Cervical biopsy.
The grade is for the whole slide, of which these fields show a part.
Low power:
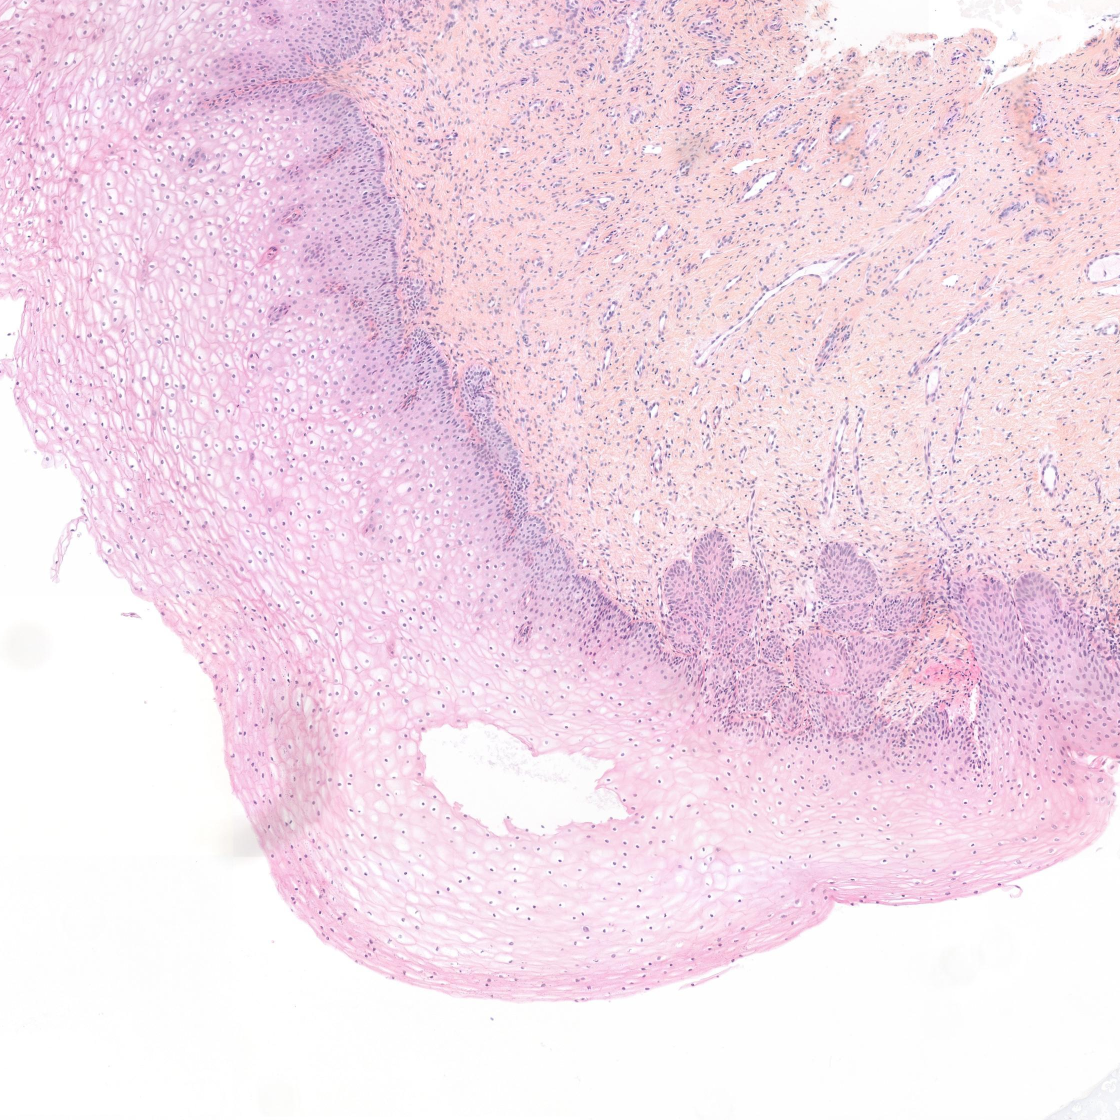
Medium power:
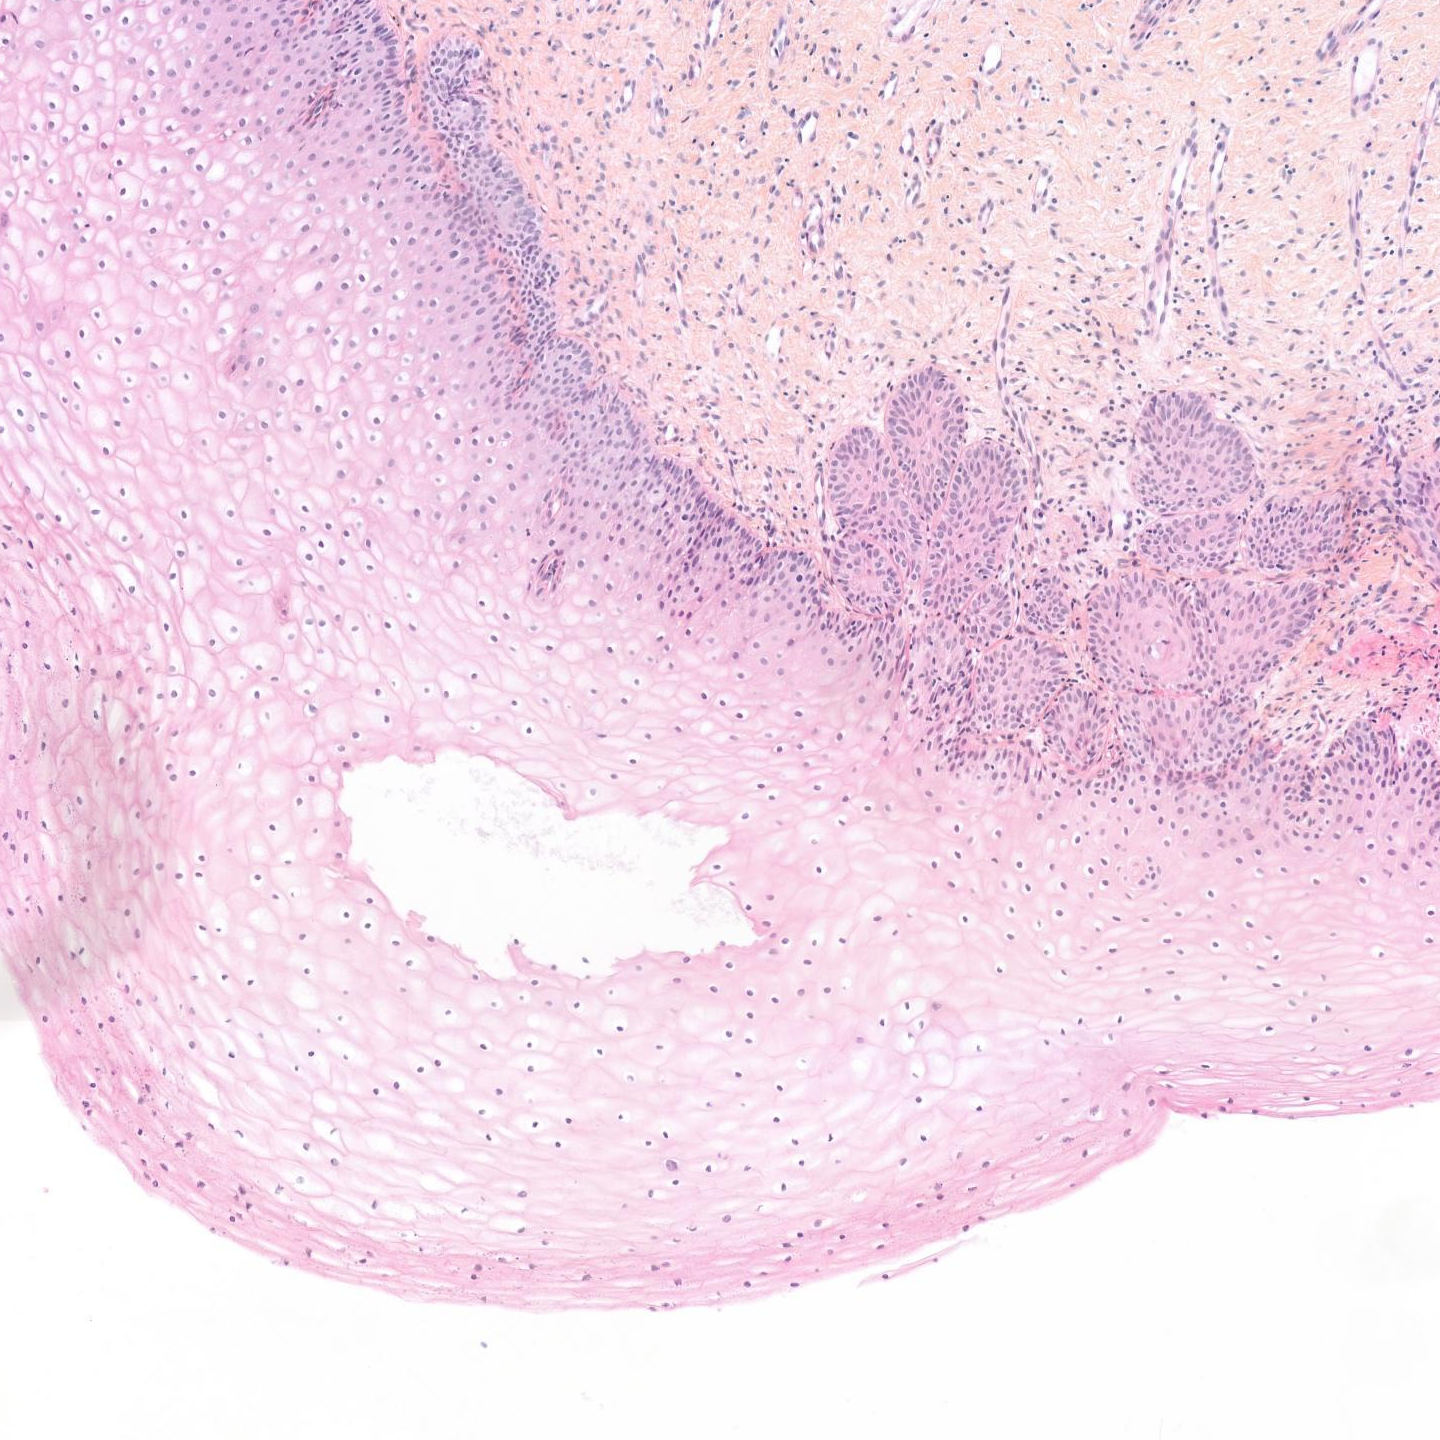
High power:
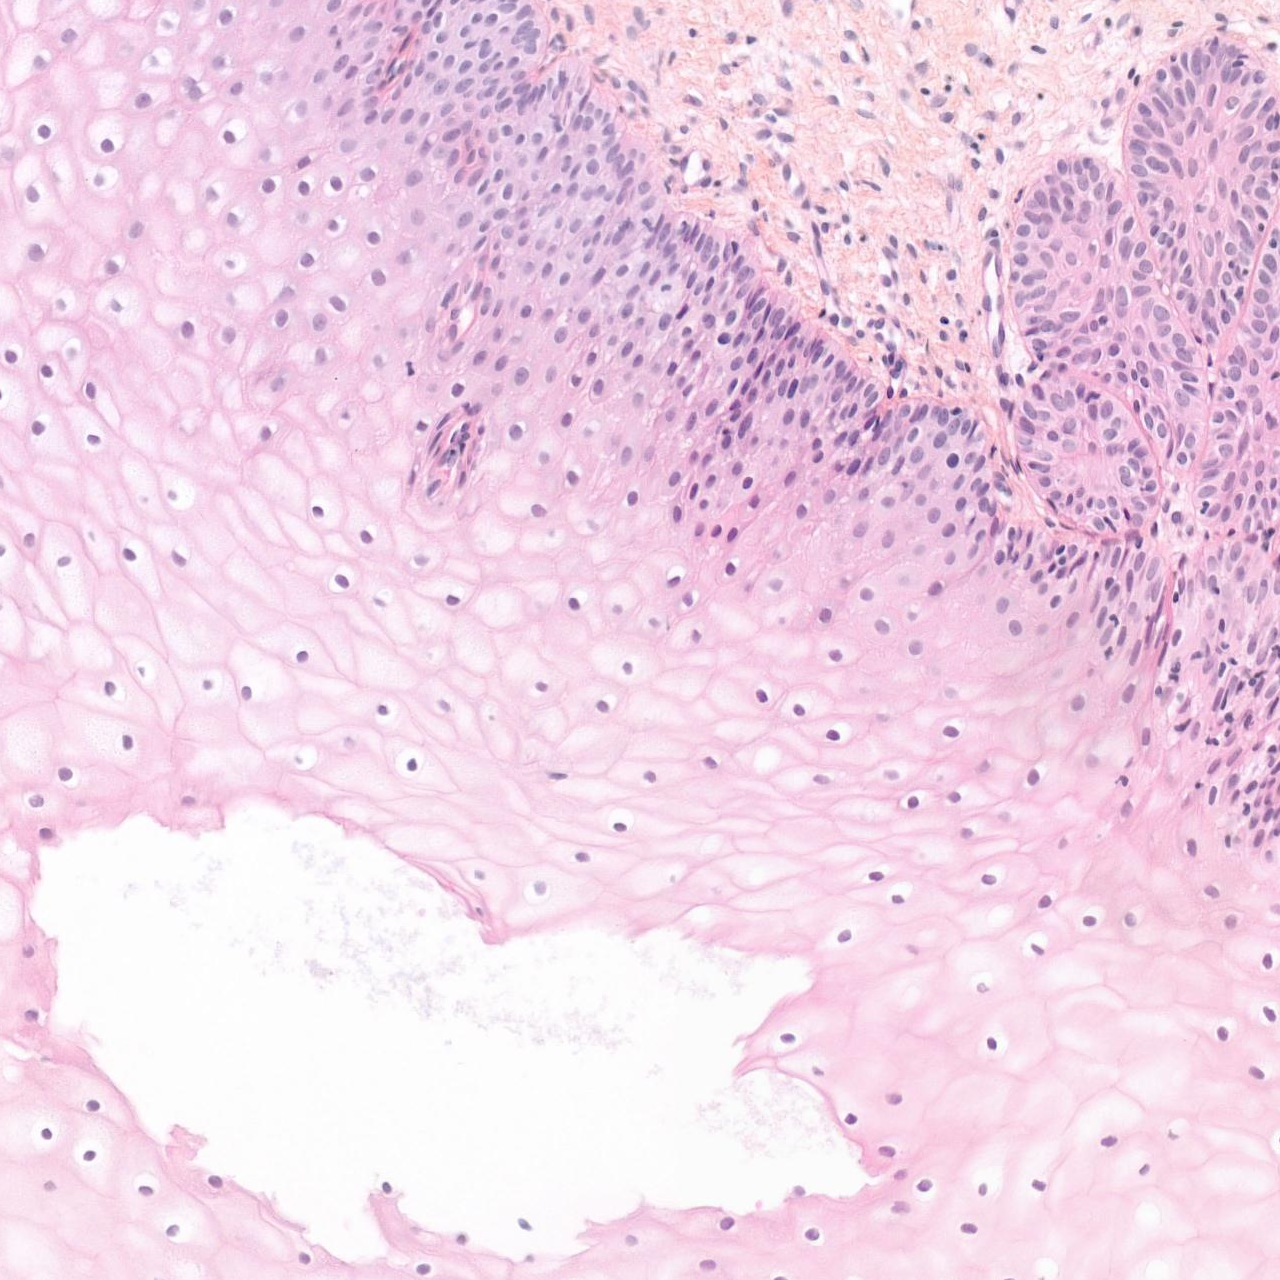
Benign (normal or subnormal).